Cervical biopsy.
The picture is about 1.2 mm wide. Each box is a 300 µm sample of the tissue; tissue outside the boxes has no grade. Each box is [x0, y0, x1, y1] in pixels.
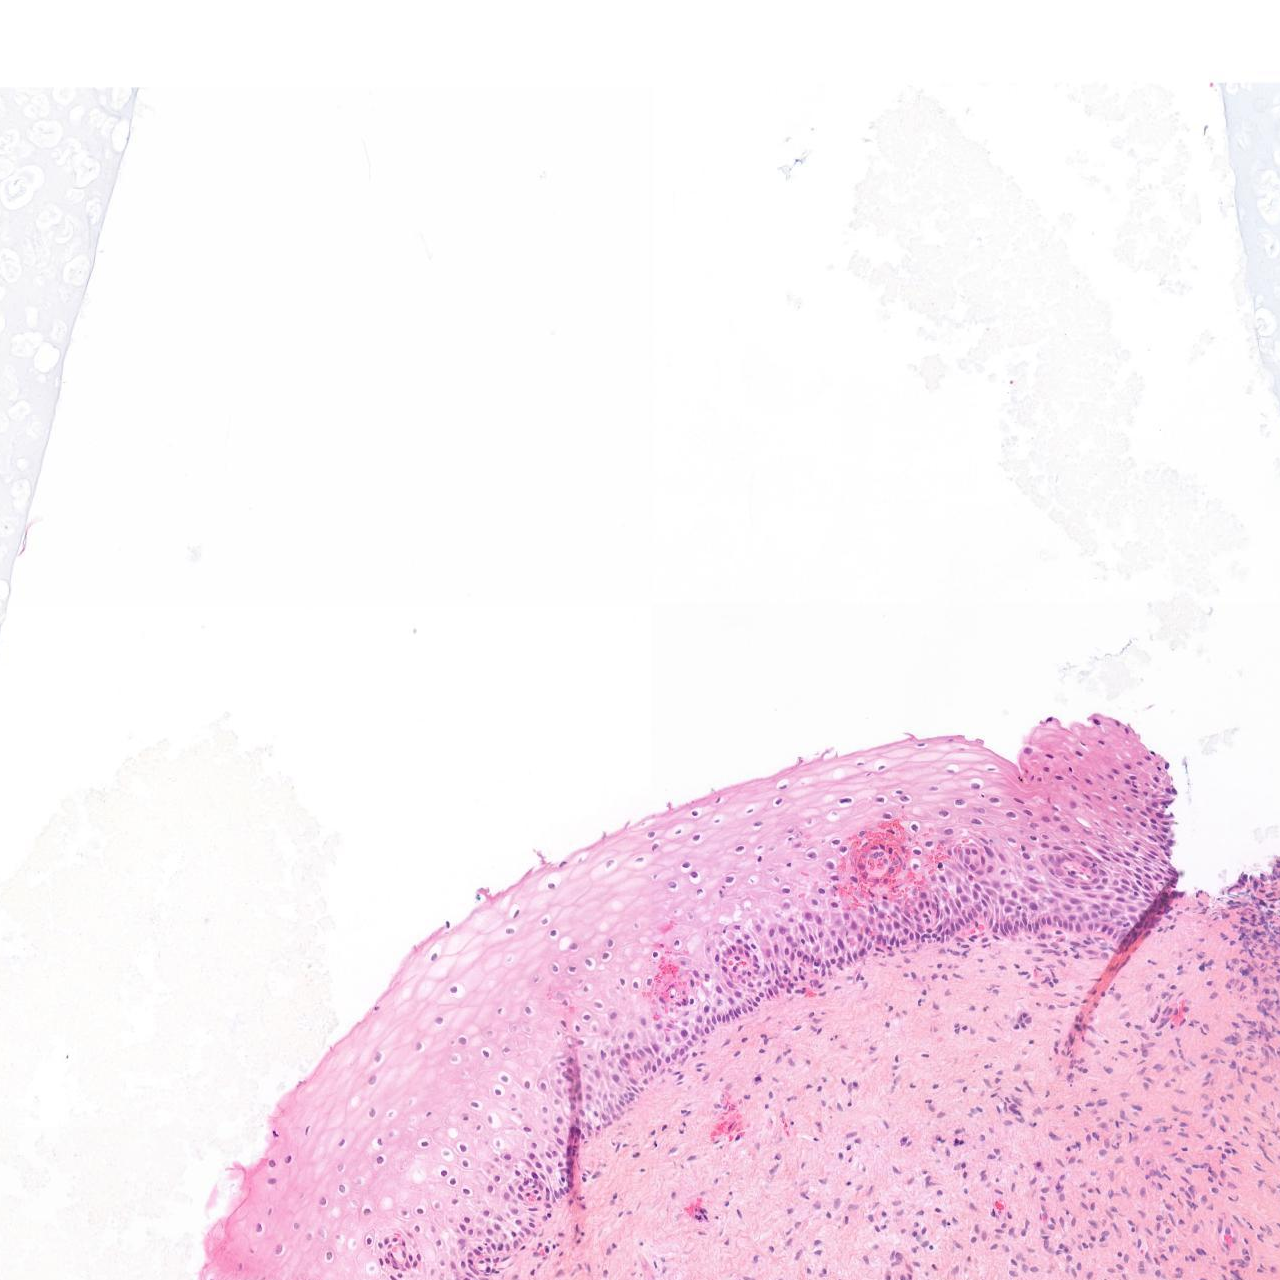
Benign: [729, 724, 1039, 1033]; [417, 995, 727, 1280]